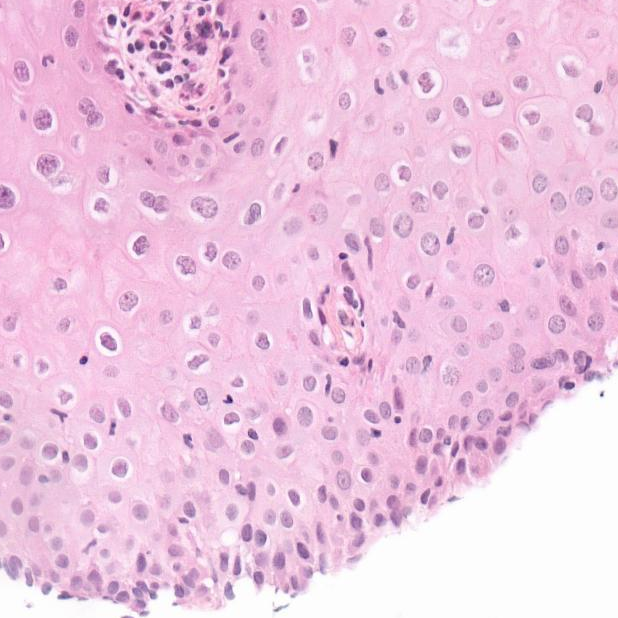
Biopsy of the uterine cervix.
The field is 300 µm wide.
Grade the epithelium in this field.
LSIL (low-grade squamous intraepithelial lesion).